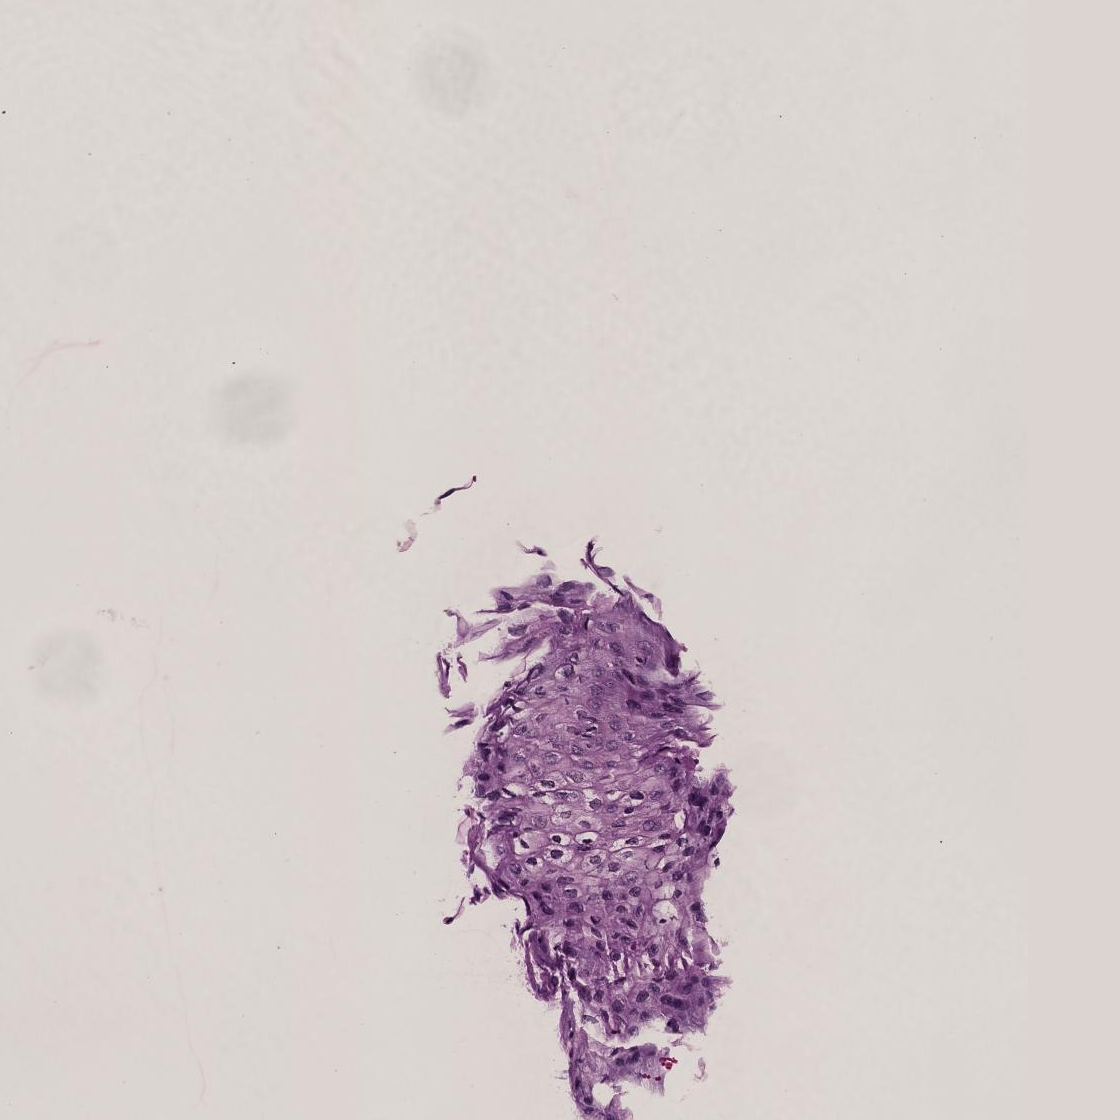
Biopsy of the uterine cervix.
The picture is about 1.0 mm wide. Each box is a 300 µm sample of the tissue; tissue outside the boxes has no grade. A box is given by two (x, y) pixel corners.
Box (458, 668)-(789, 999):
LSIL (low-grade squamous intraepithelial lesion).